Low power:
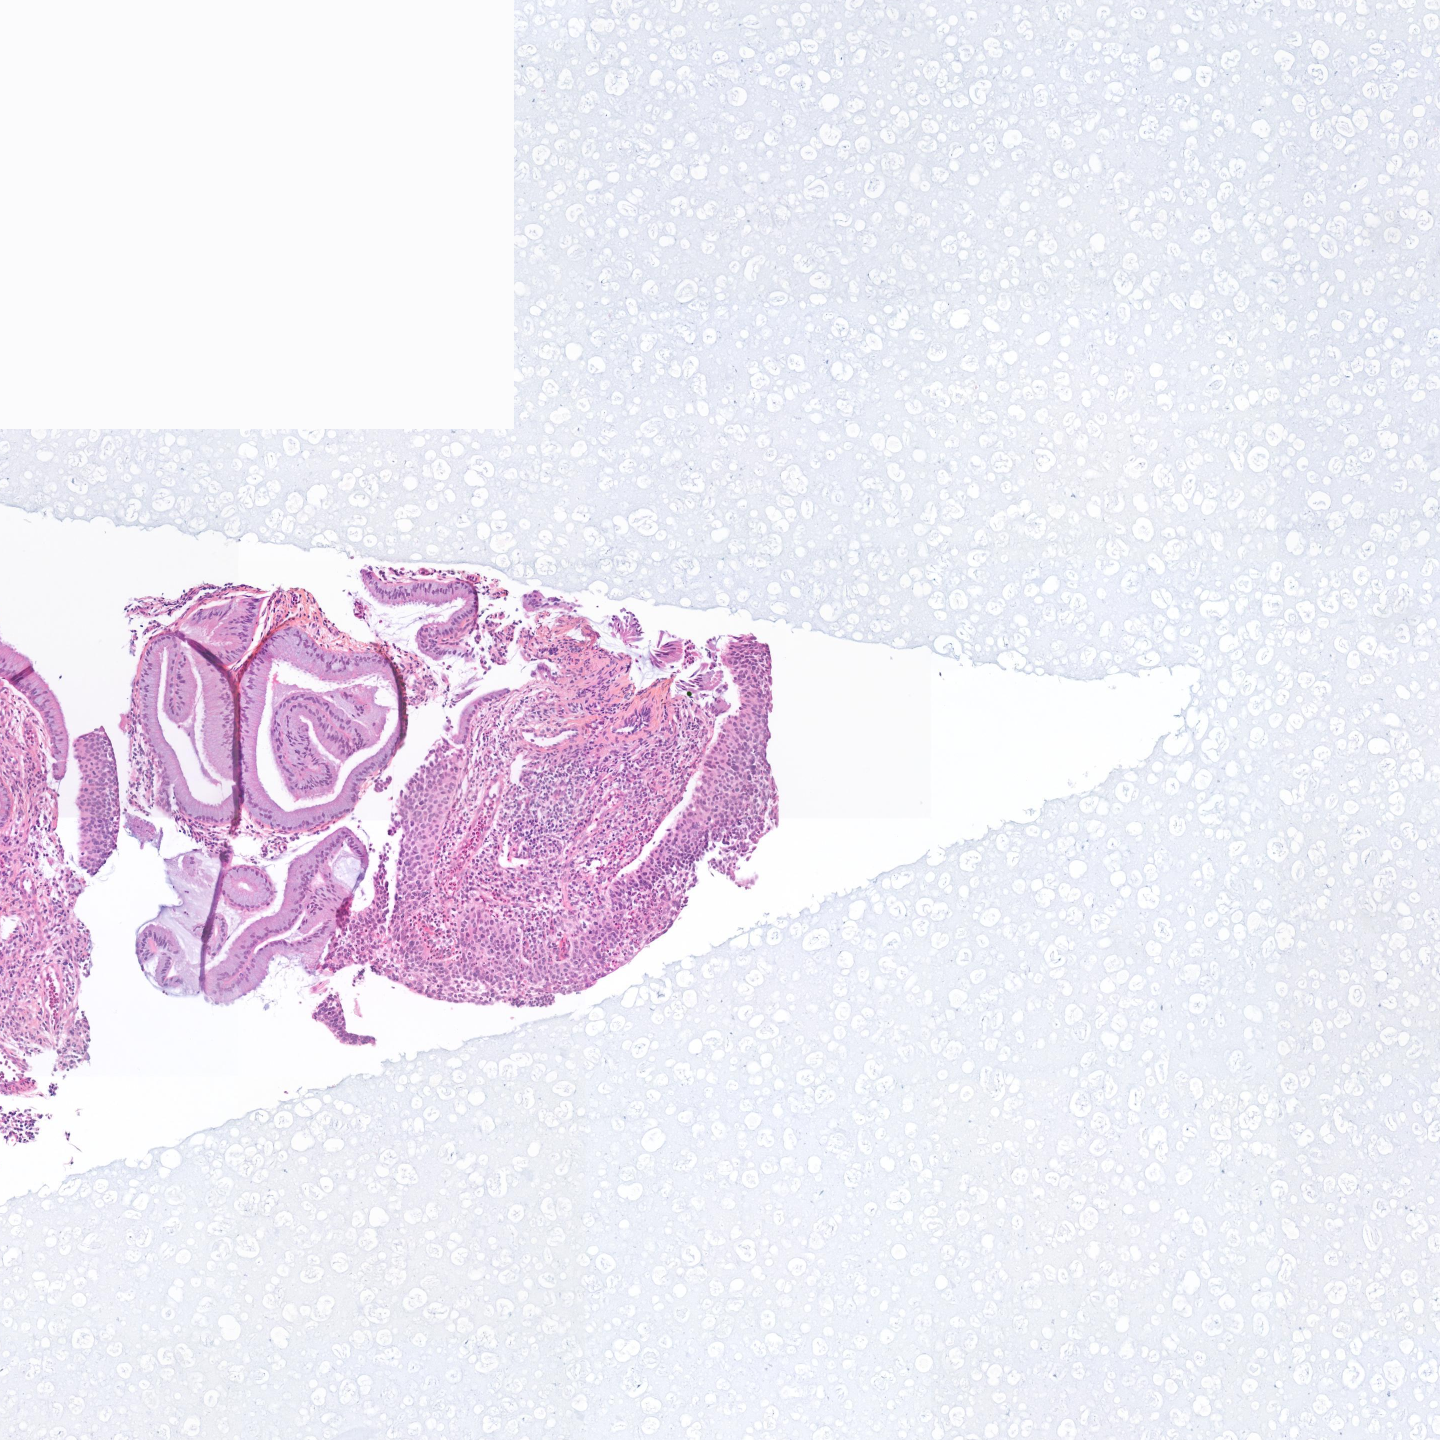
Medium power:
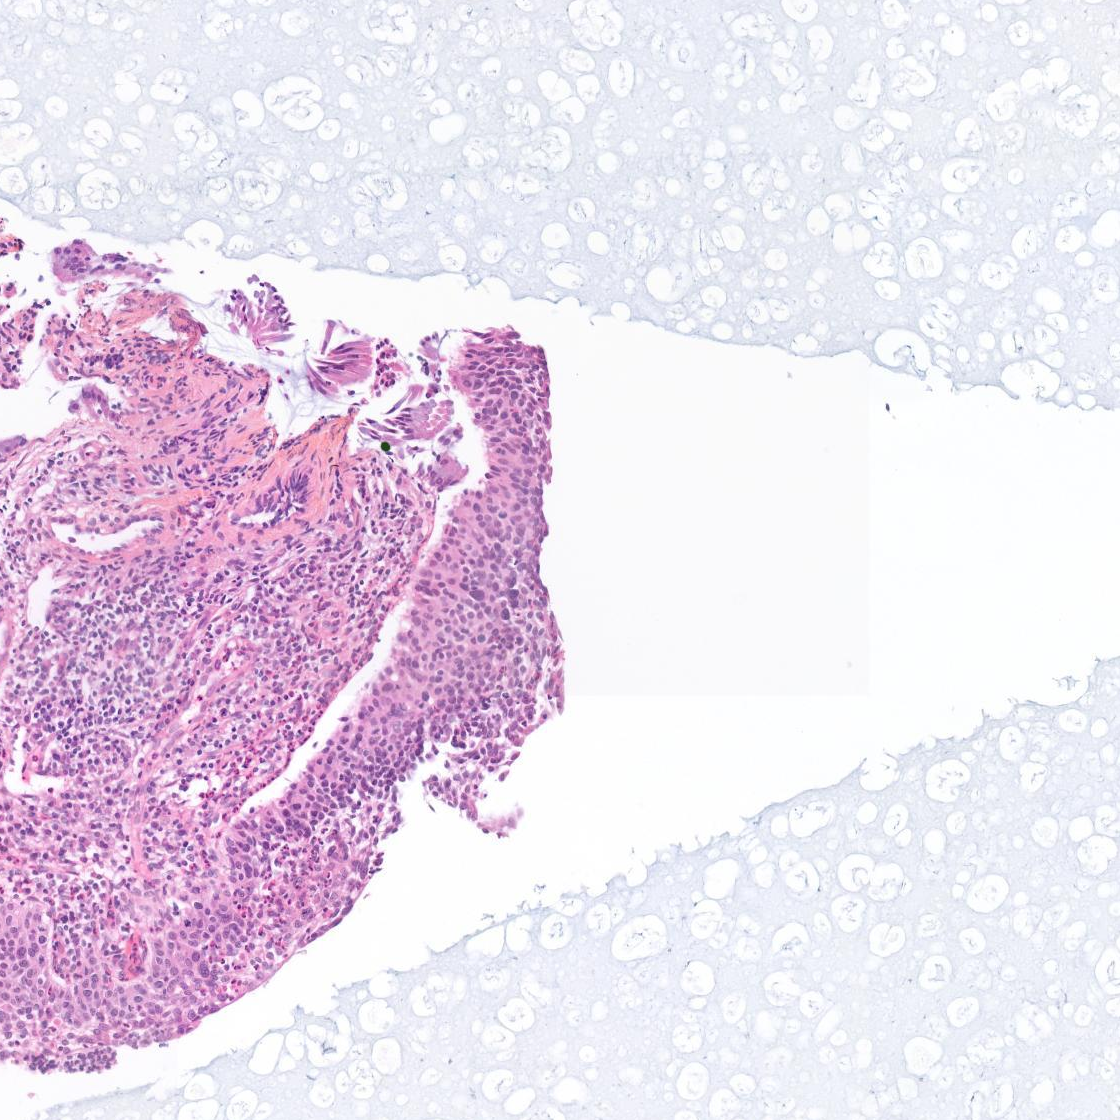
Cervical biopsy.
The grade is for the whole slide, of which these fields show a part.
High-grade squamous intraepithelial lesion.